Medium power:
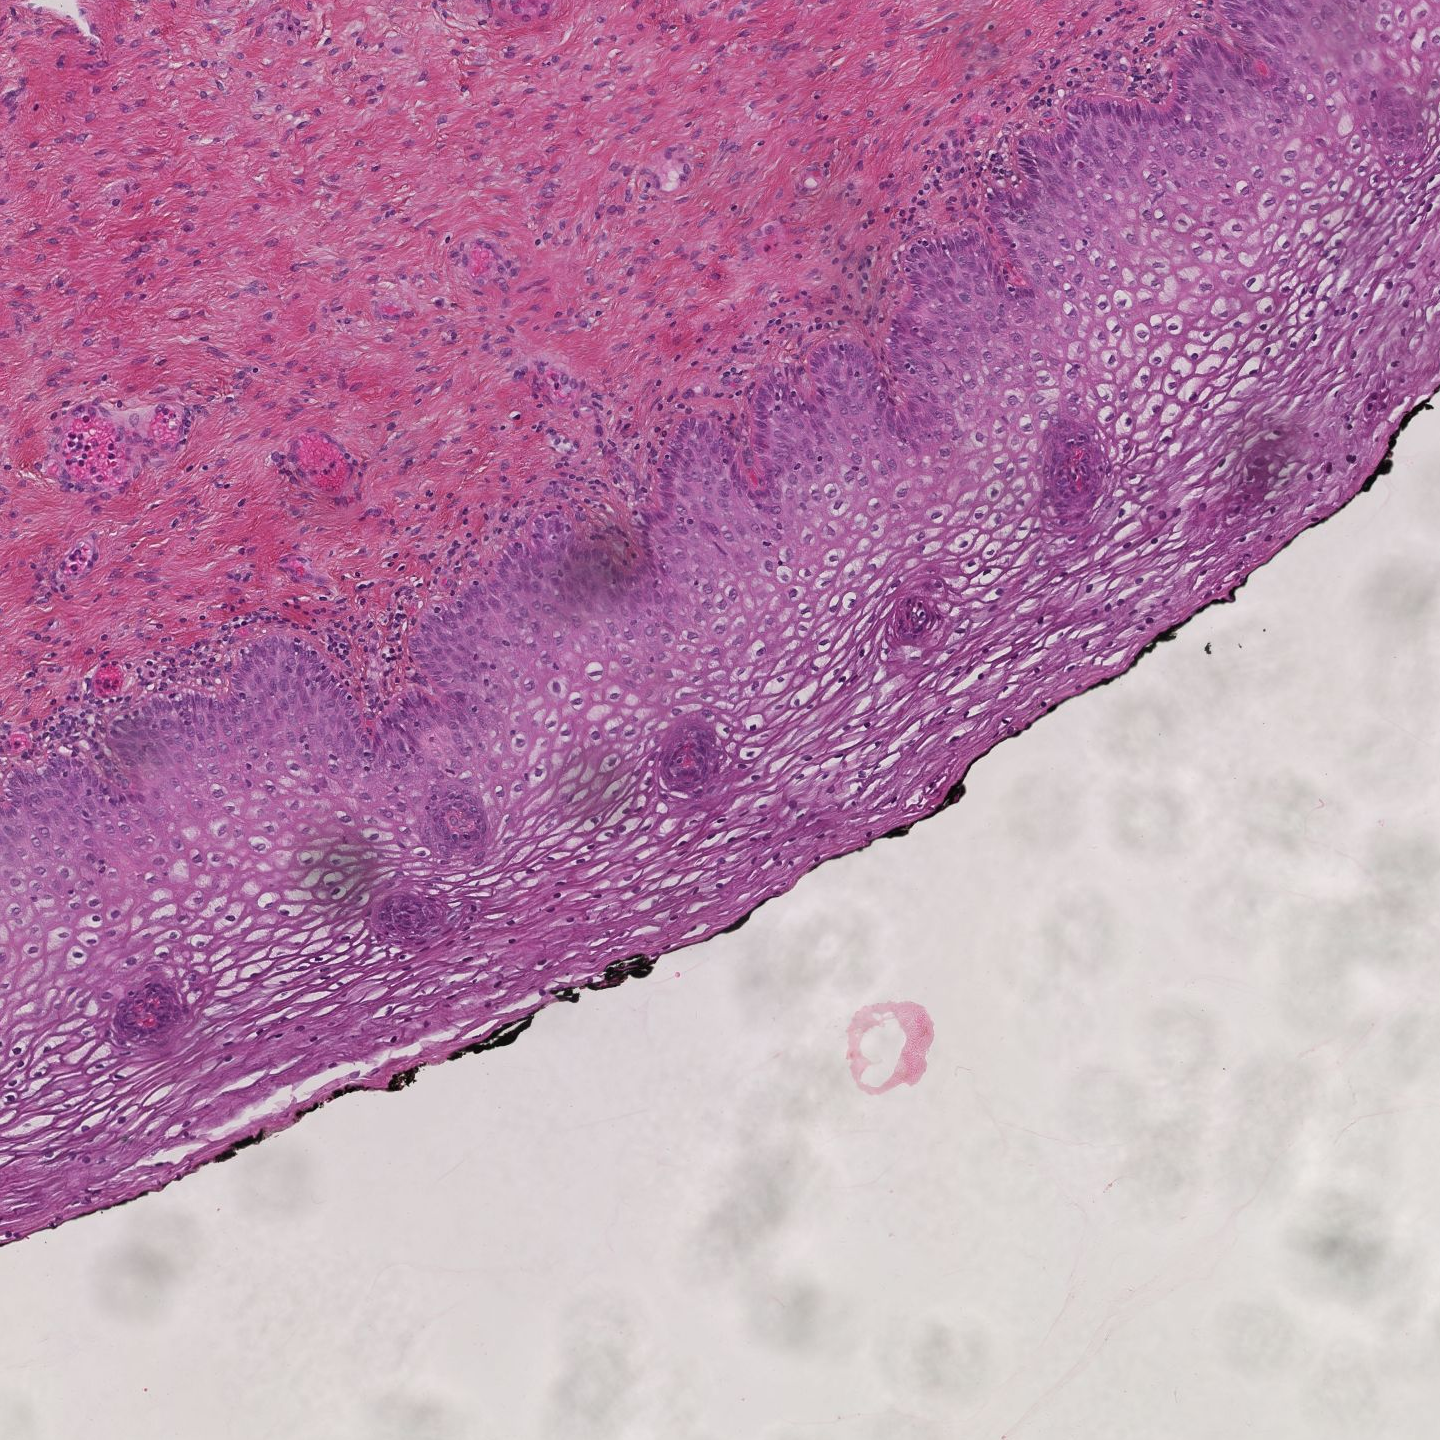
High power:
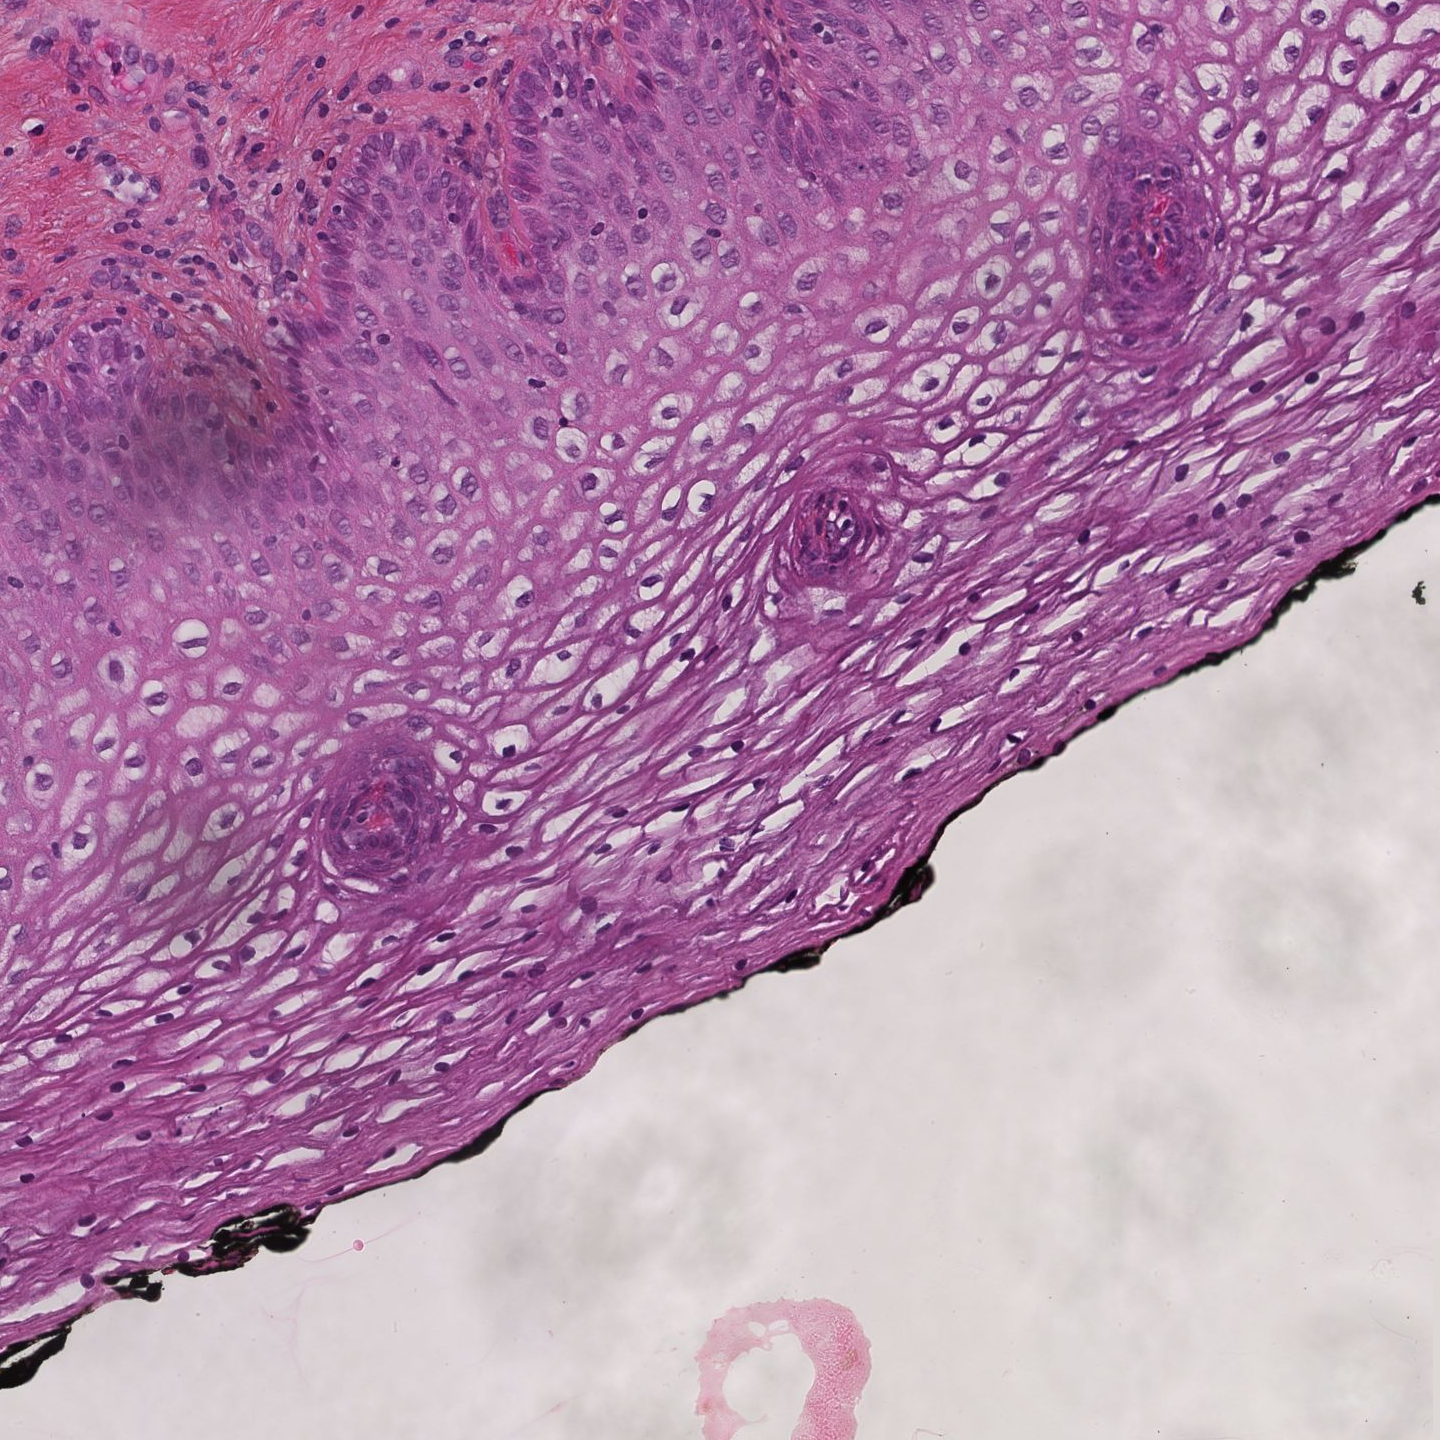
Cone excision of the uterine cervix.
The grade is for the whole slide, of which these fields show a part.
Benign.